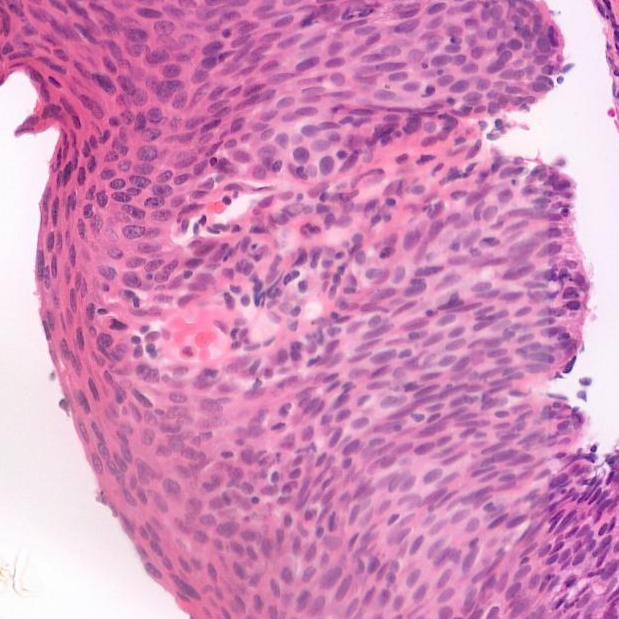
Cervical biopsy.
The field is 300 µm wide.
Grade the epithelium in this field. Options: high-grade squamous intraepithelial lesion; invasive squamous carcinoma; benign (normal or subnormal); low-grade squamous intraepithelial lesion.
High-grade squamous intraepithelial lesion.